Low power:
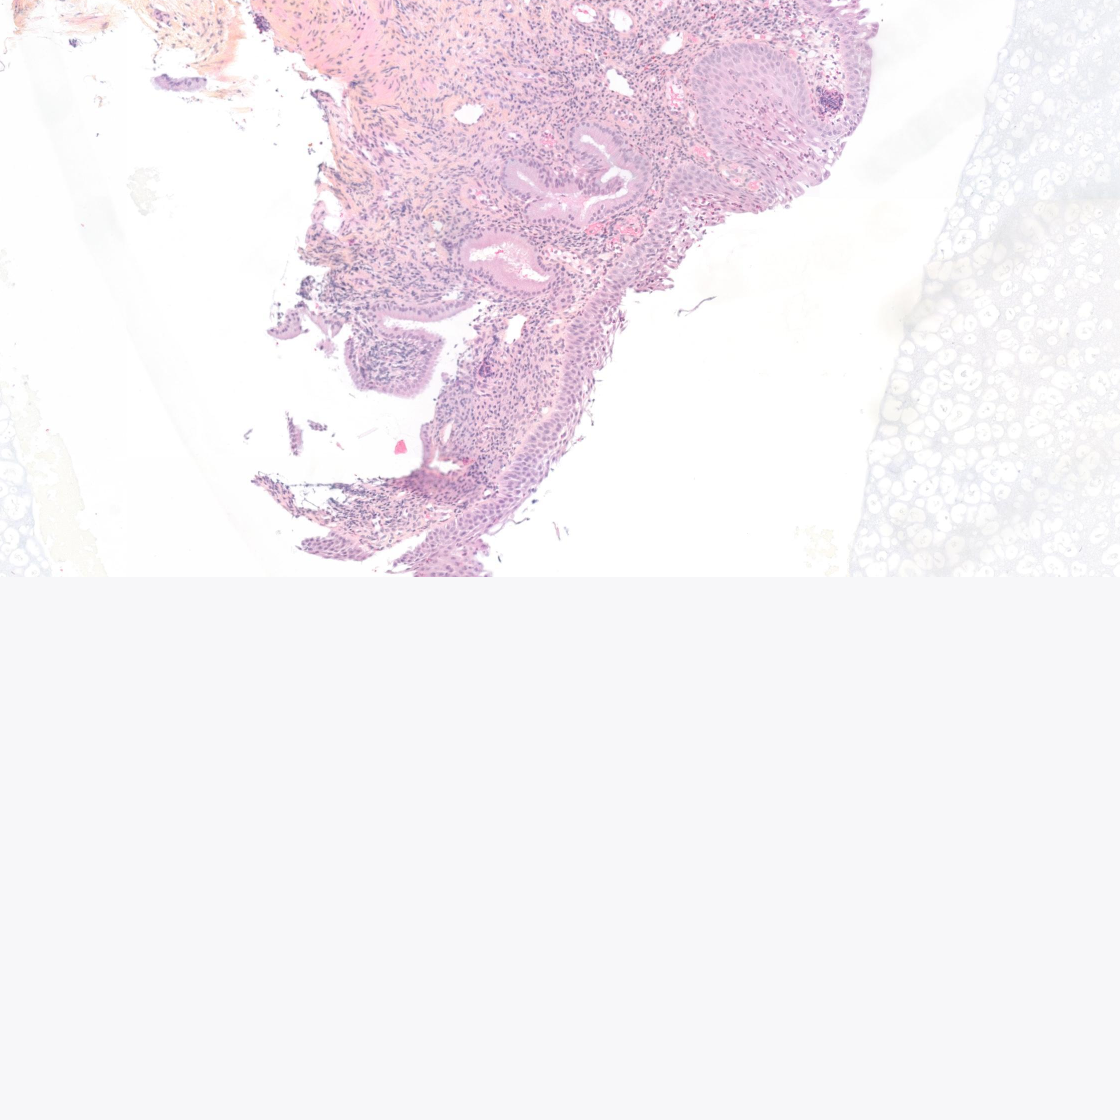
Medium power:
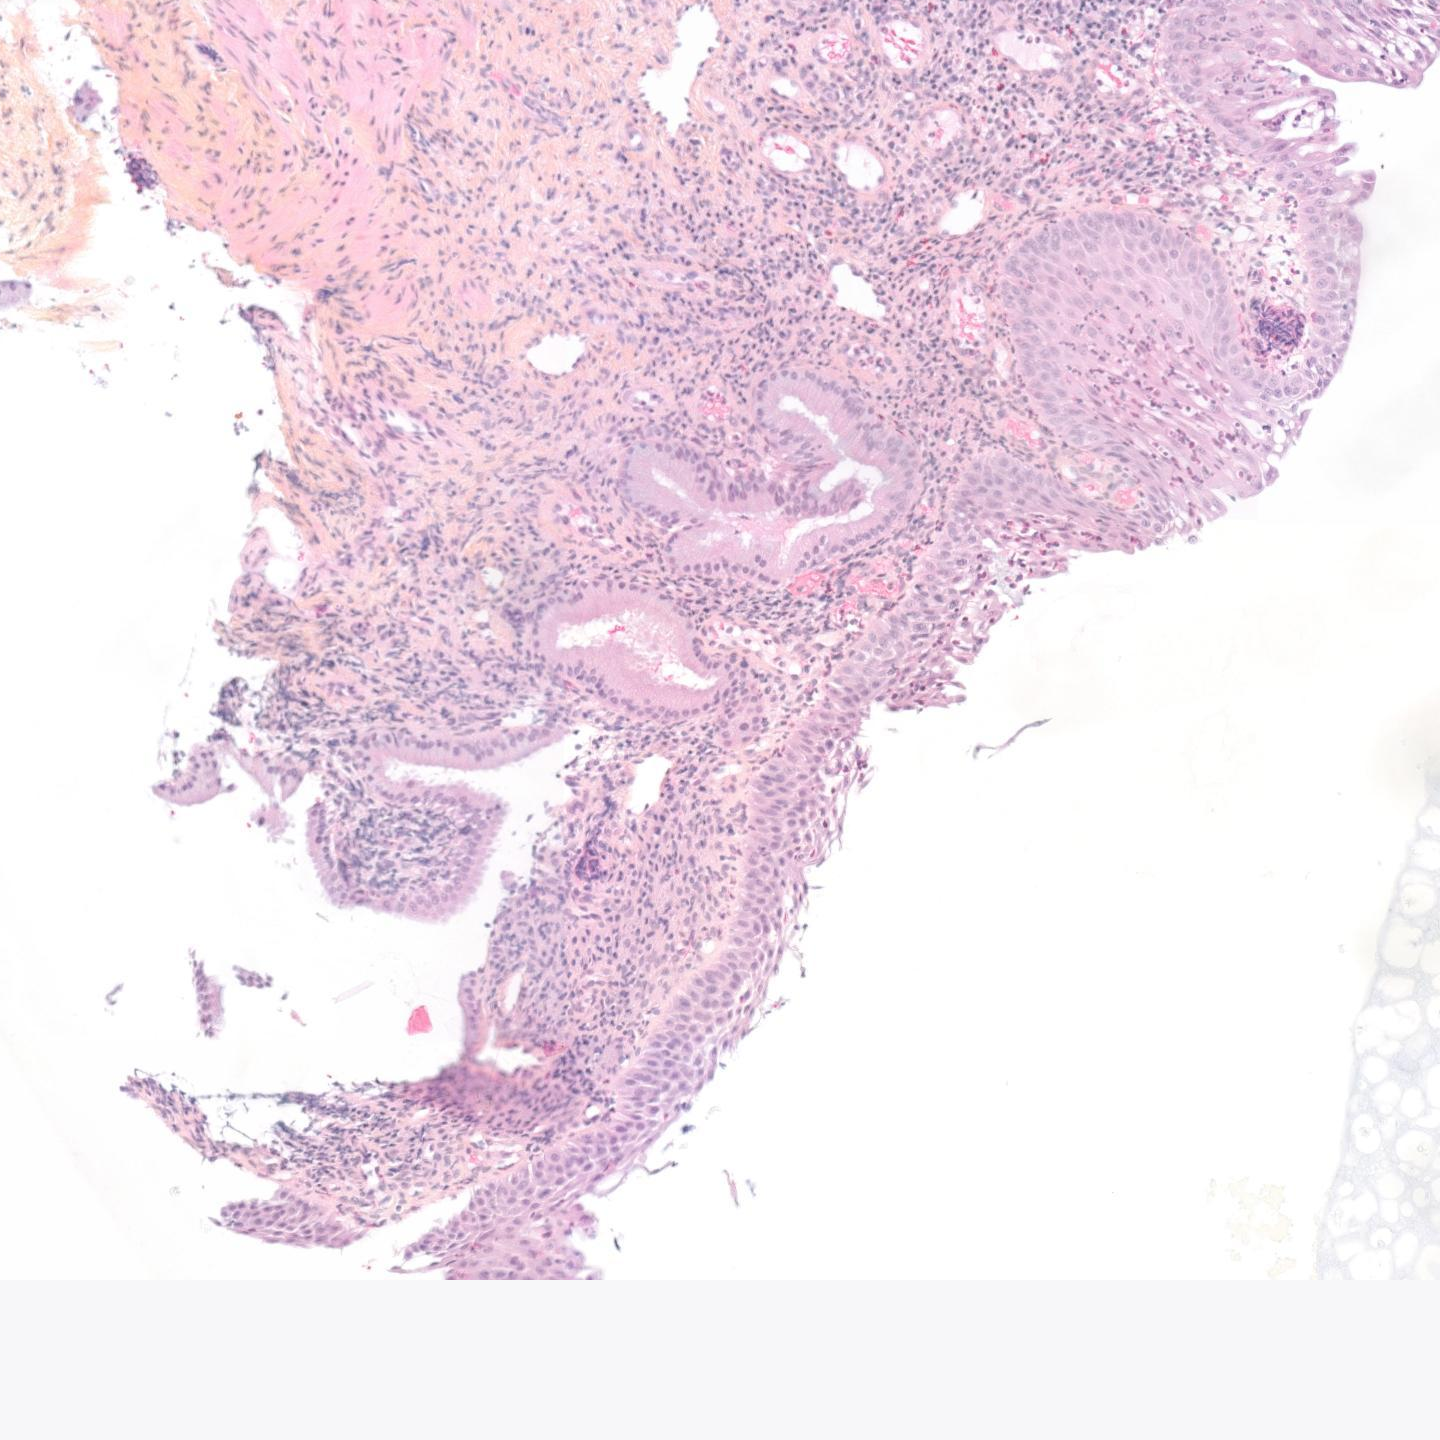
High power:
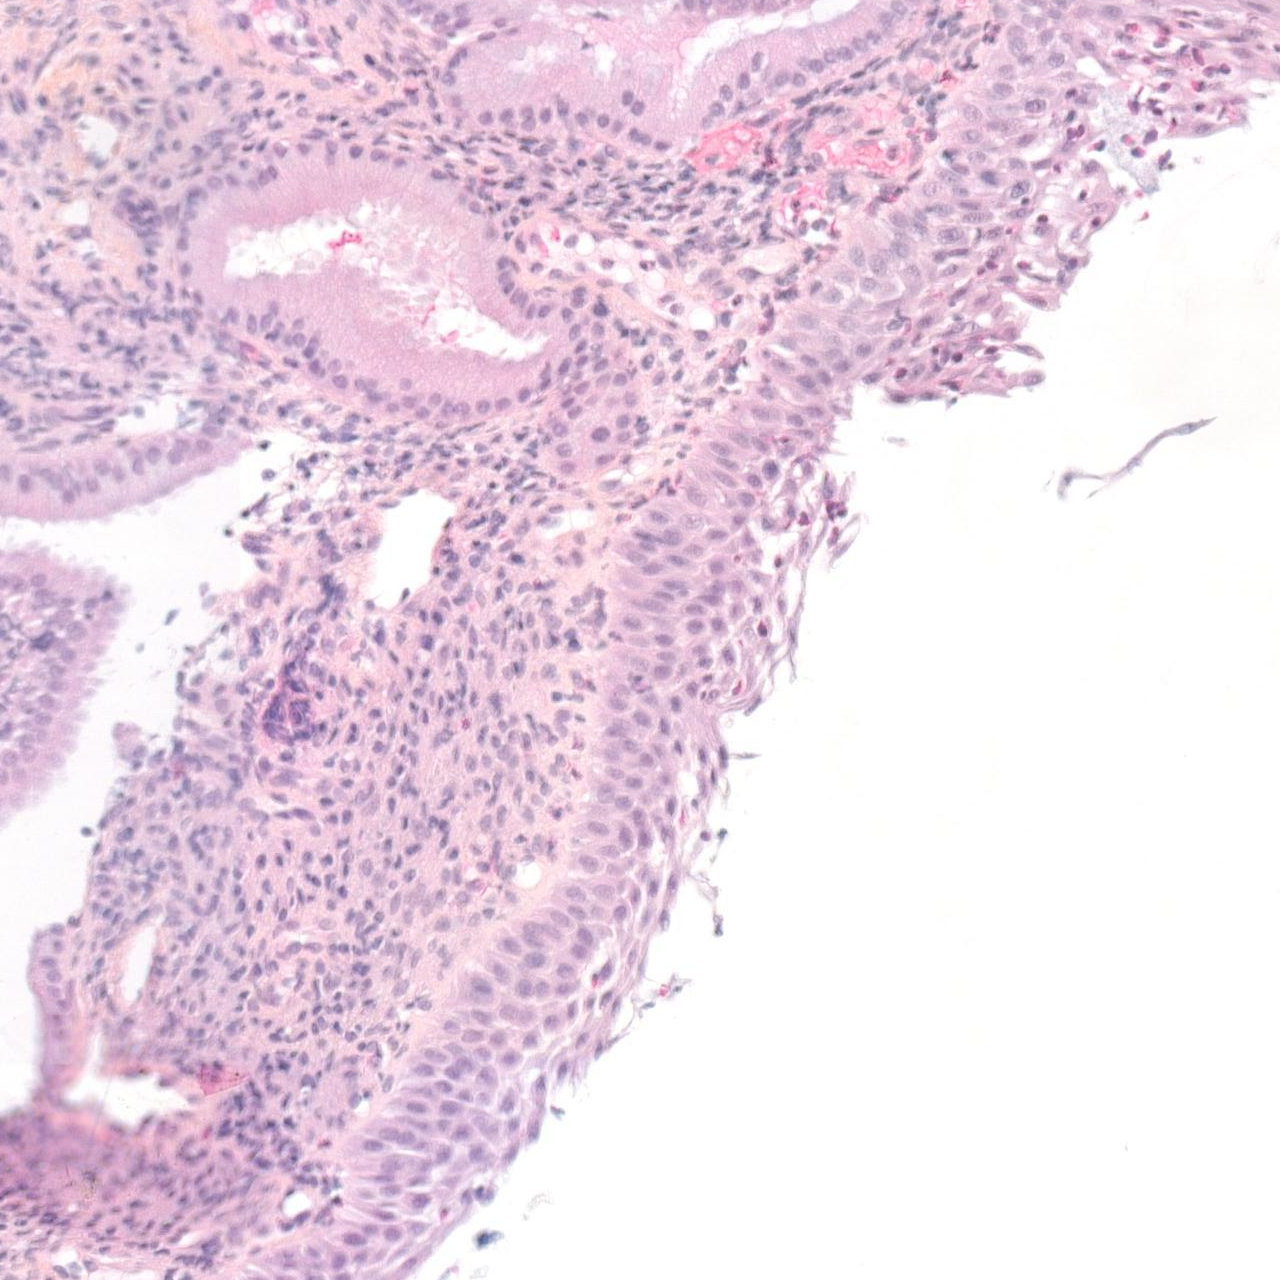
Biopsy of the uterine cervix.
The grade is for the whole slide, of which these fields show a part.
Most severe finding on the slide: benign.